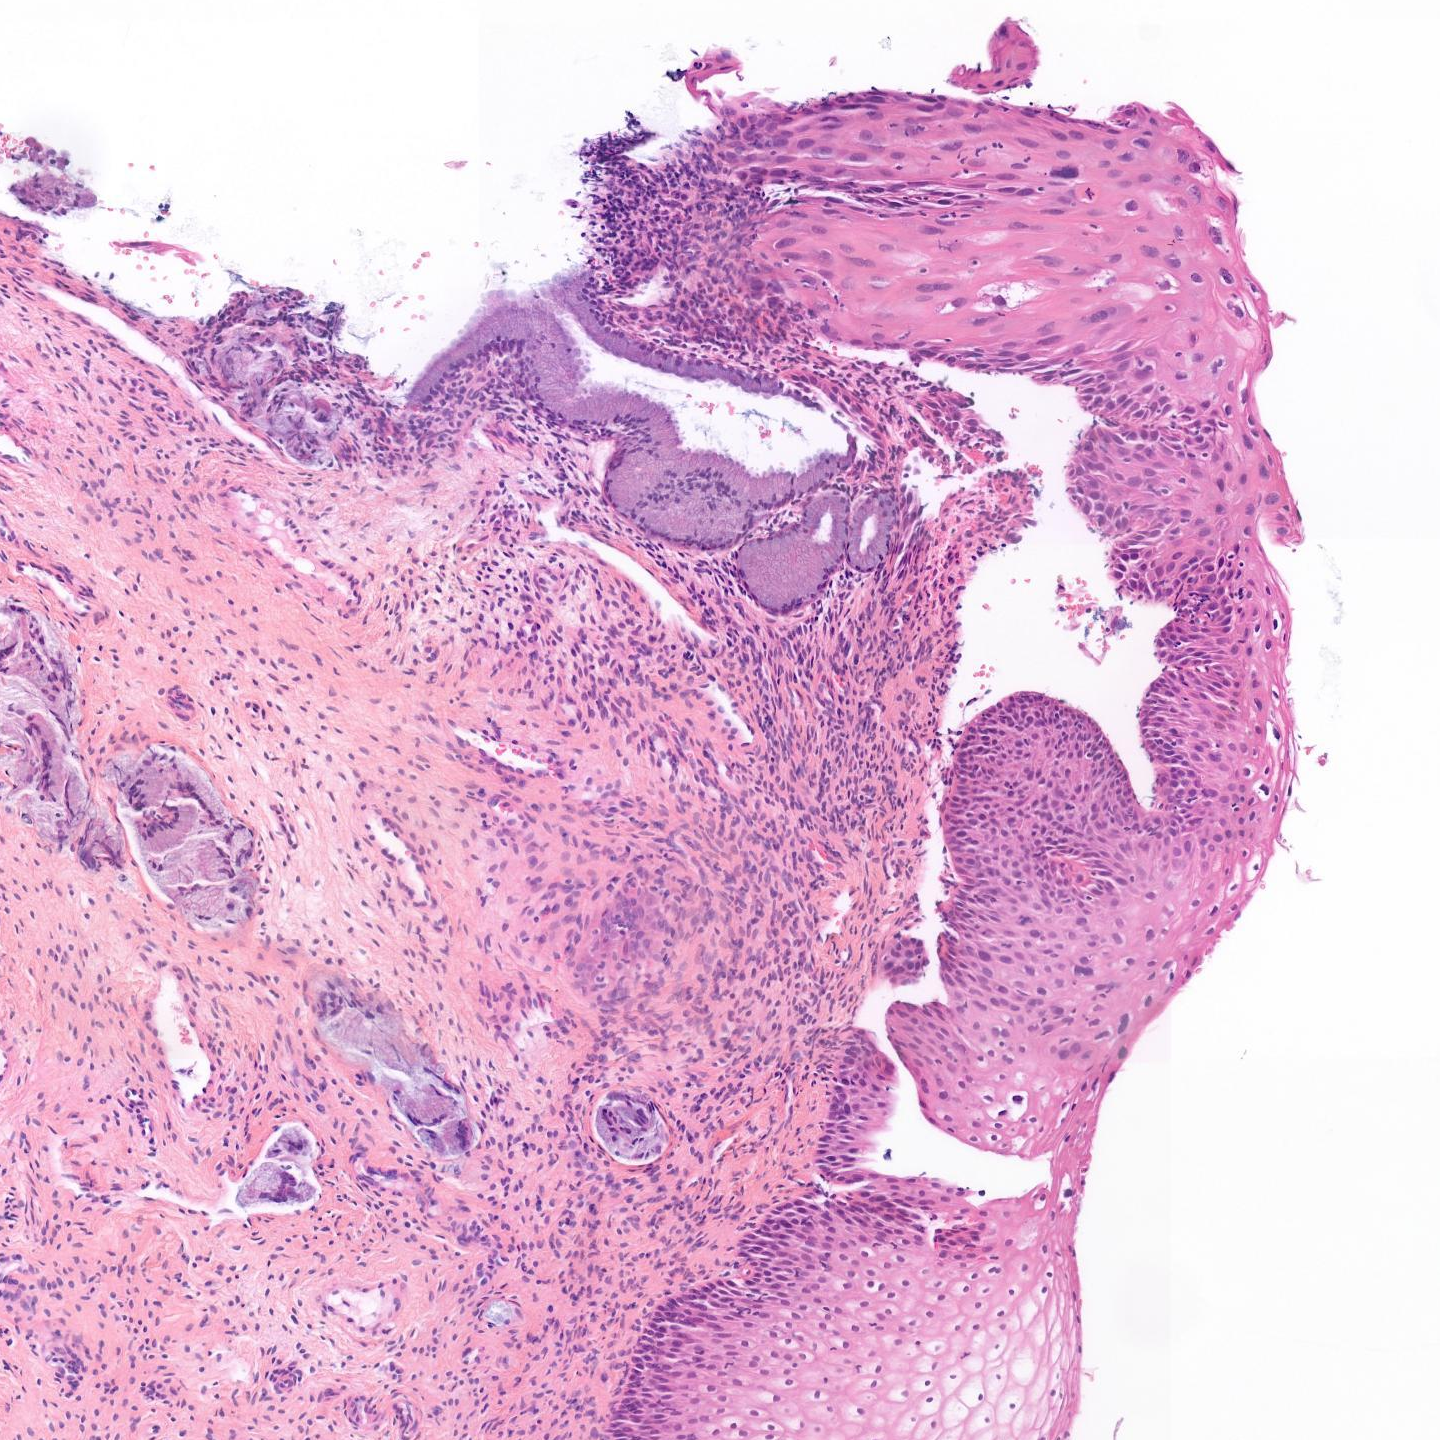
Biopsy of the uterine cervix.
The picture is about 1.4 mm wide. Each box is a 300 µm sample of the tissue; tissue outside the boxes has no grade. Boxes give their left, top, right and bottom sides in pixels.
LSIL (low-grade squamous intraepithelial lesion): left=808, top=58, right=1117, bottom=367; left=1018, top=475, right=1328, bottom=784; left=826, top=699, right=1136, bottom=1008